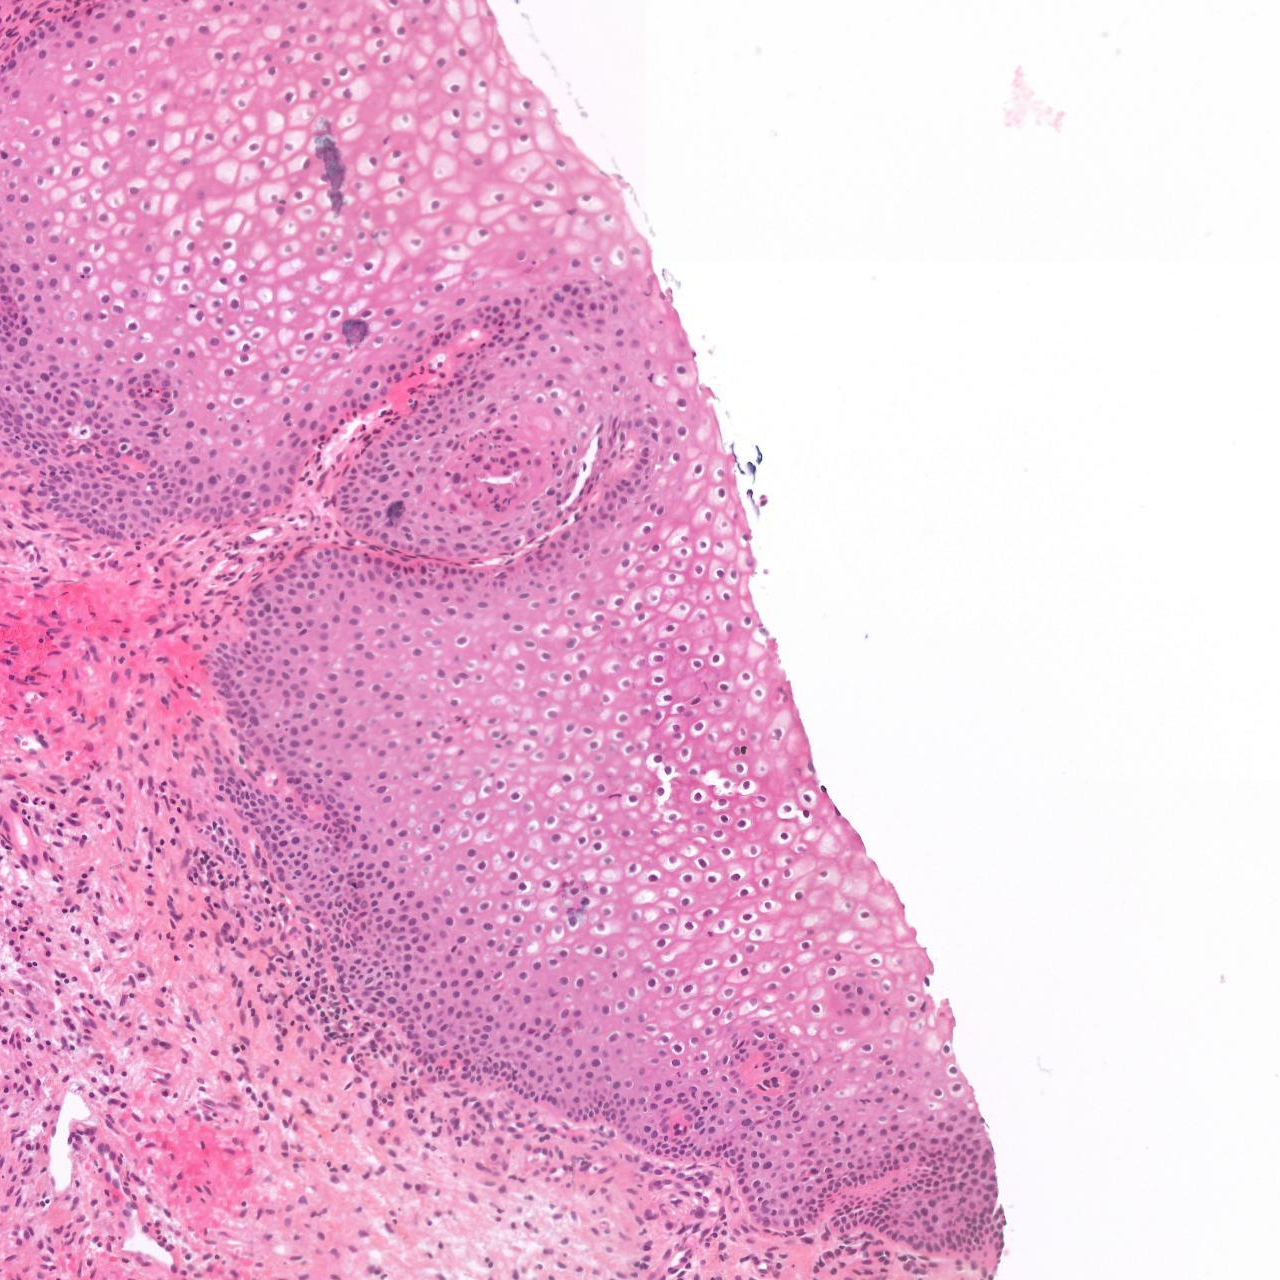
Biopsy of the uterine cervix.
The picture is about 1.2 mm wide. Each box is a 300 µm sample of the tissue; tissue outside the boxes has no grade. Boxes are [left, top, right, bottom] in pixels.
Benign: [0, 214, 214, 523]; [436, 796, 746, 1105]